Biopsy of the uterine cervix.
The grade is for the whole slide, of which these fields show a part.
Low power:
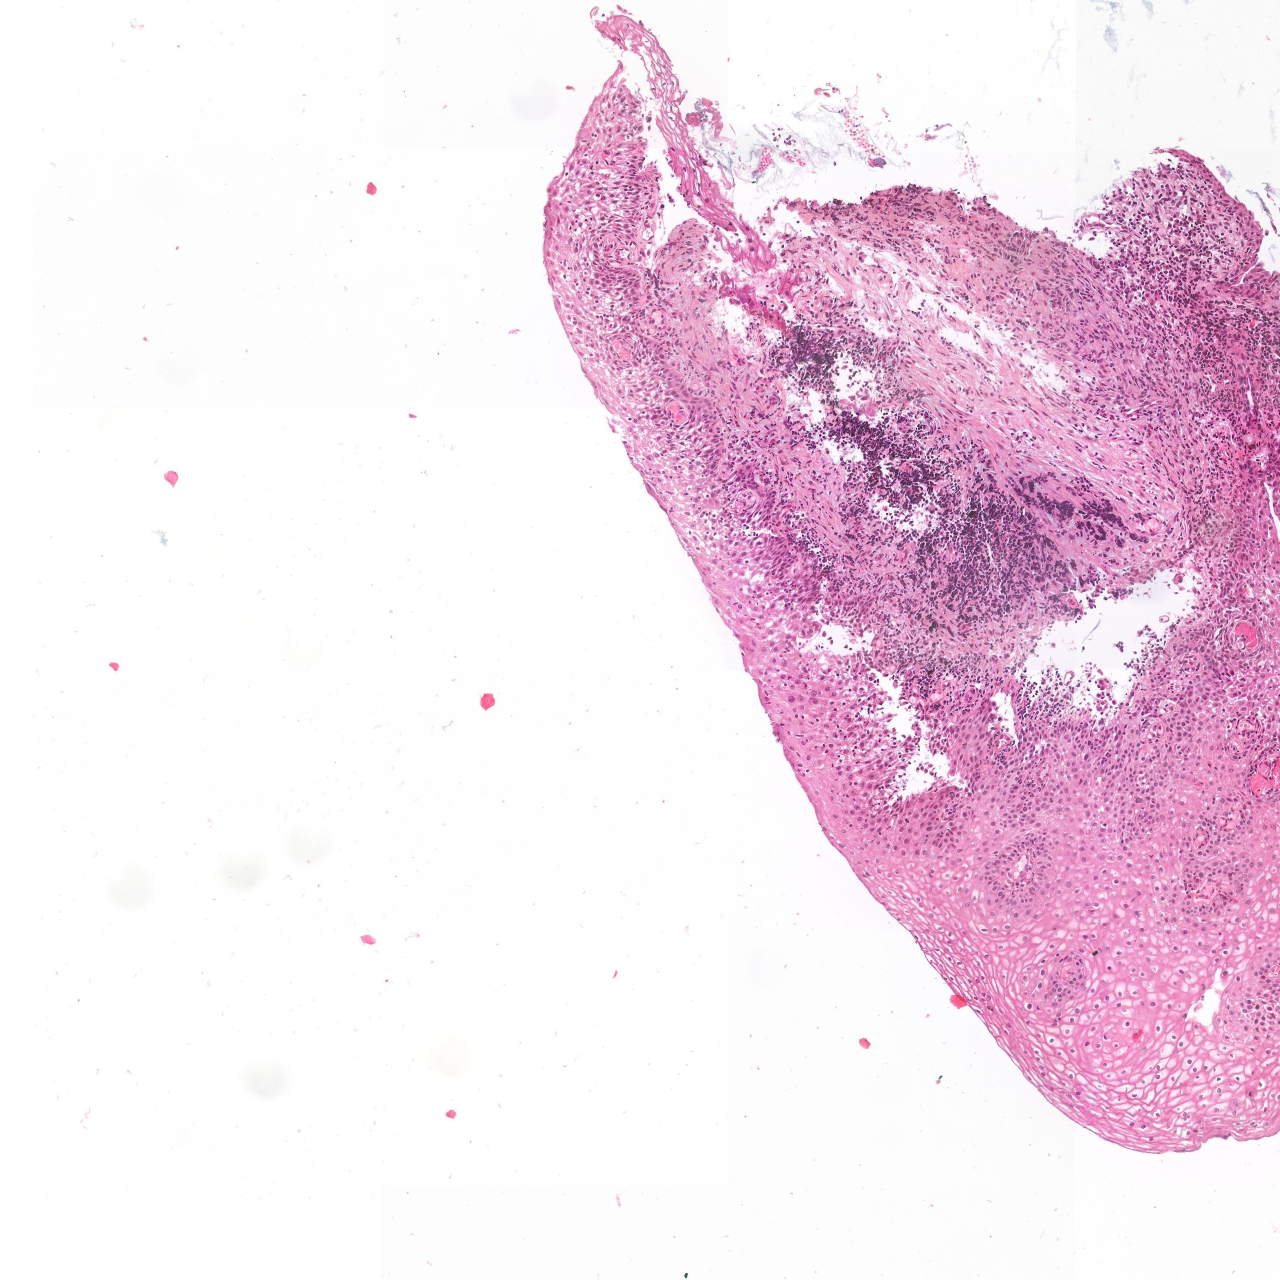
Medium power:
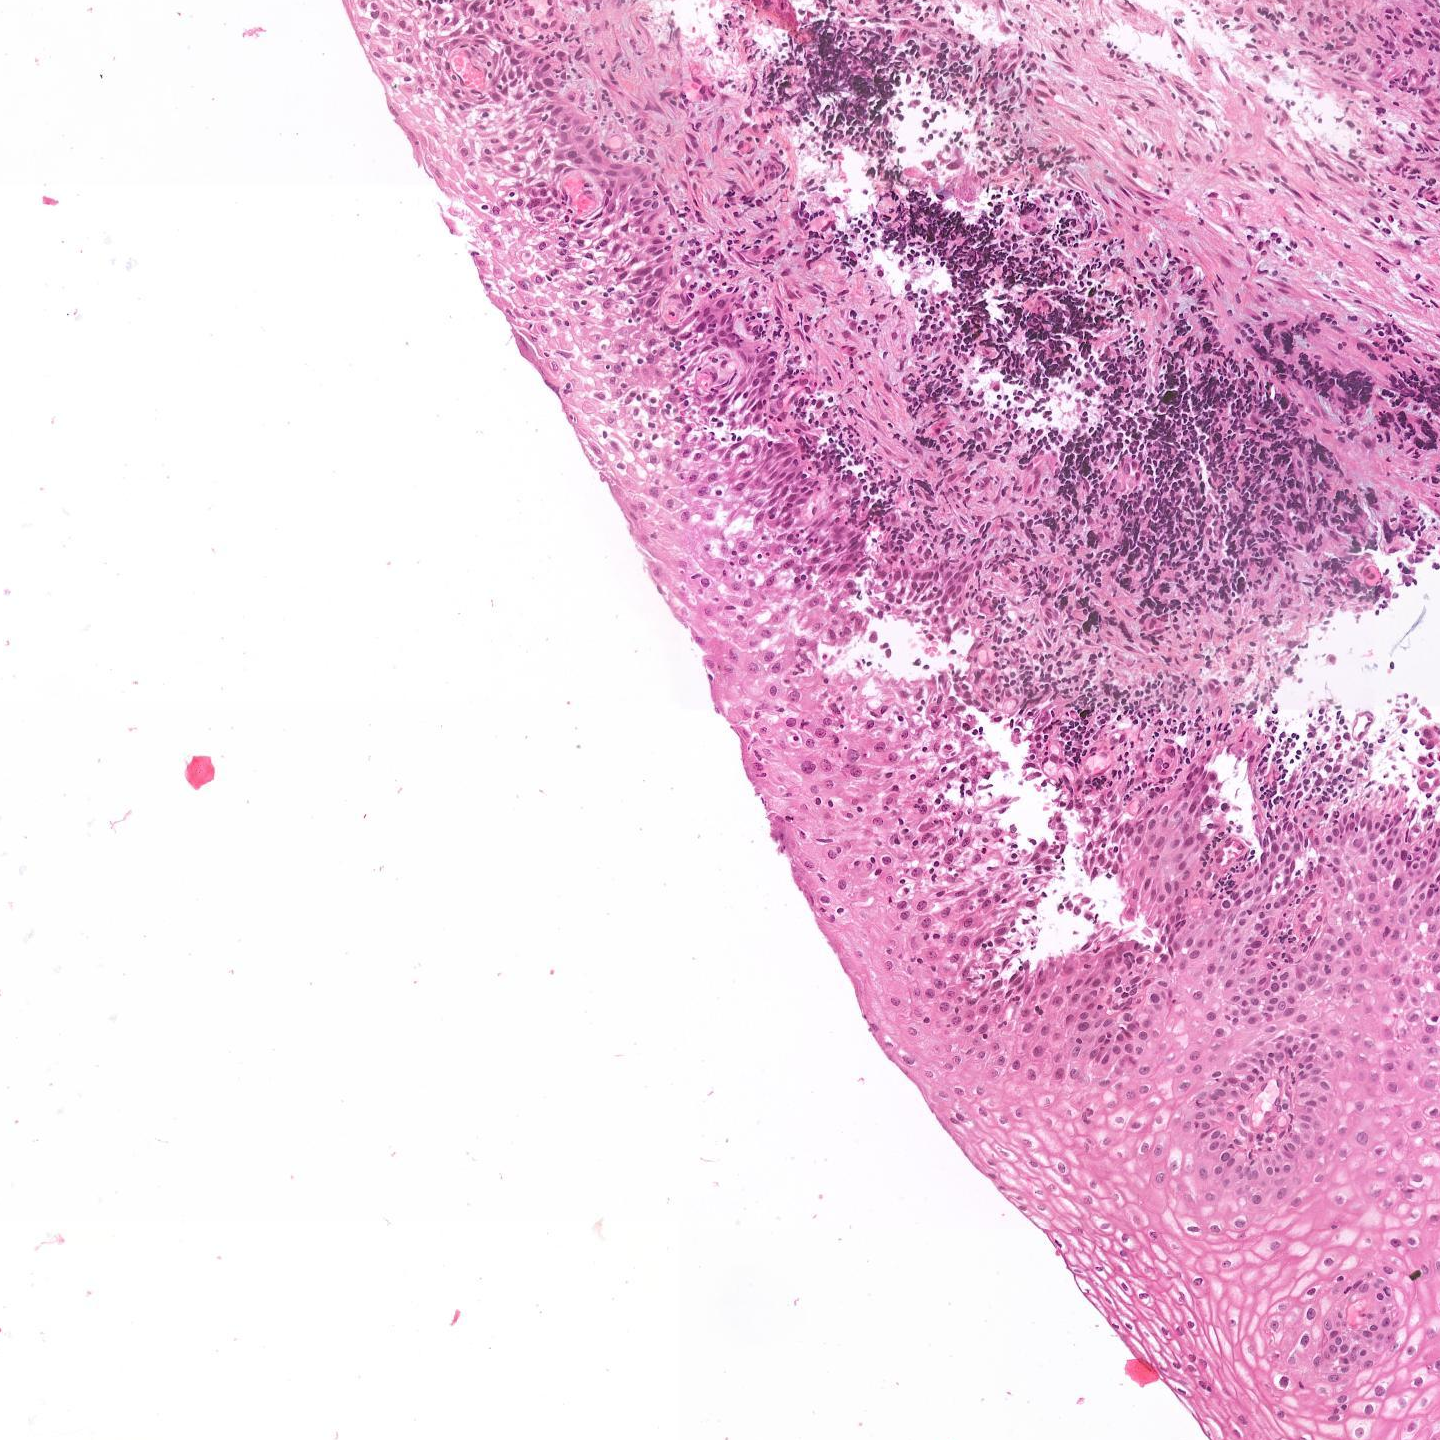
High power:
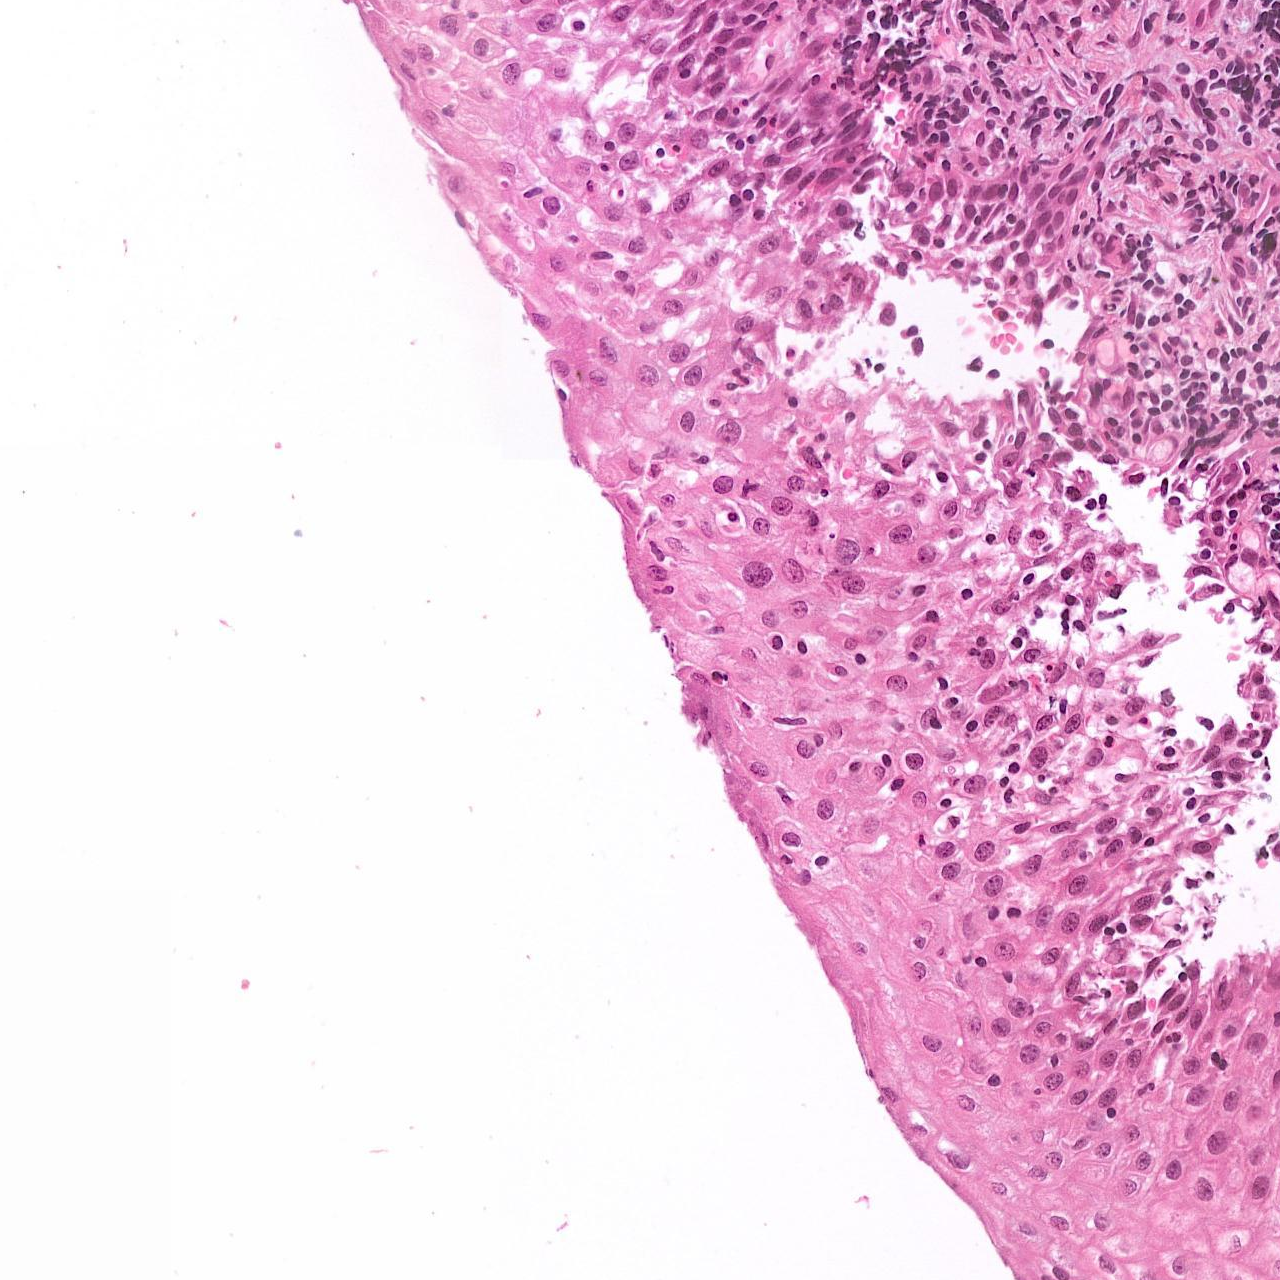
Benign (normal or subnormal).